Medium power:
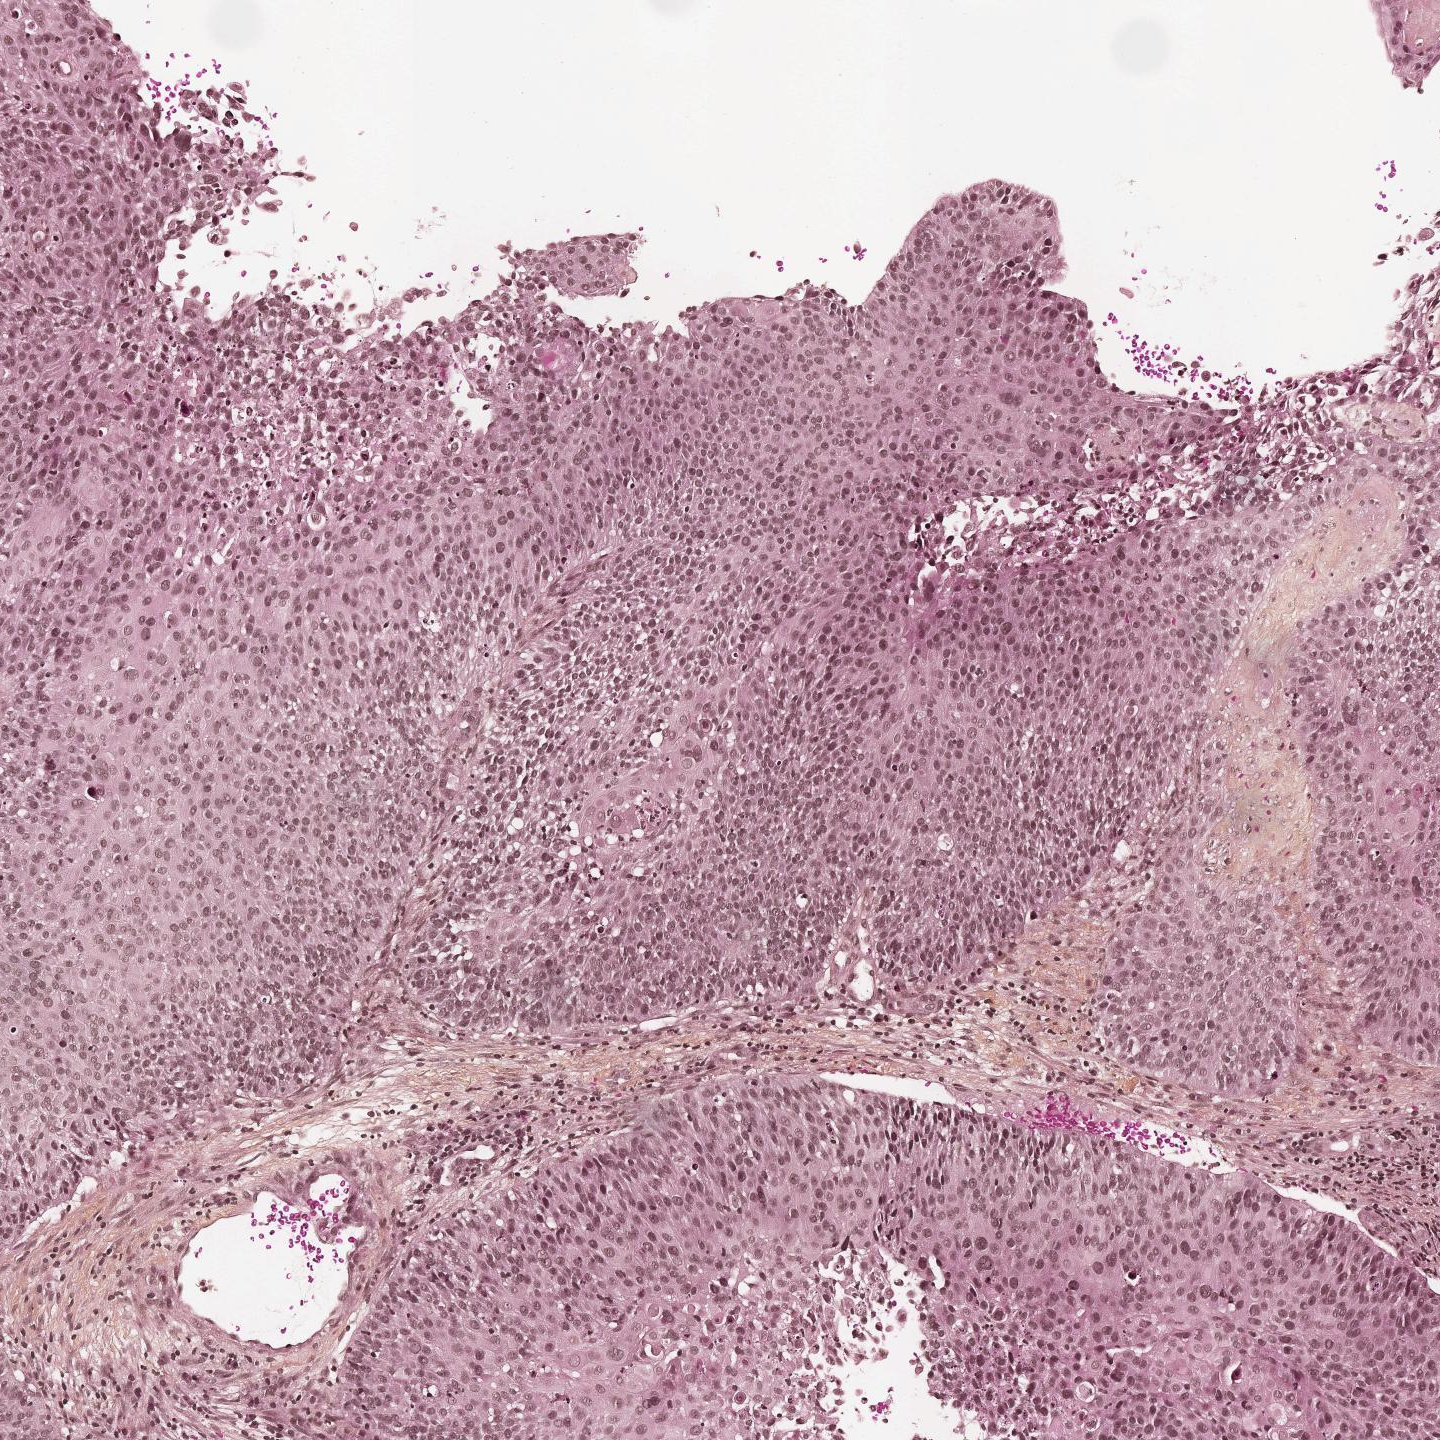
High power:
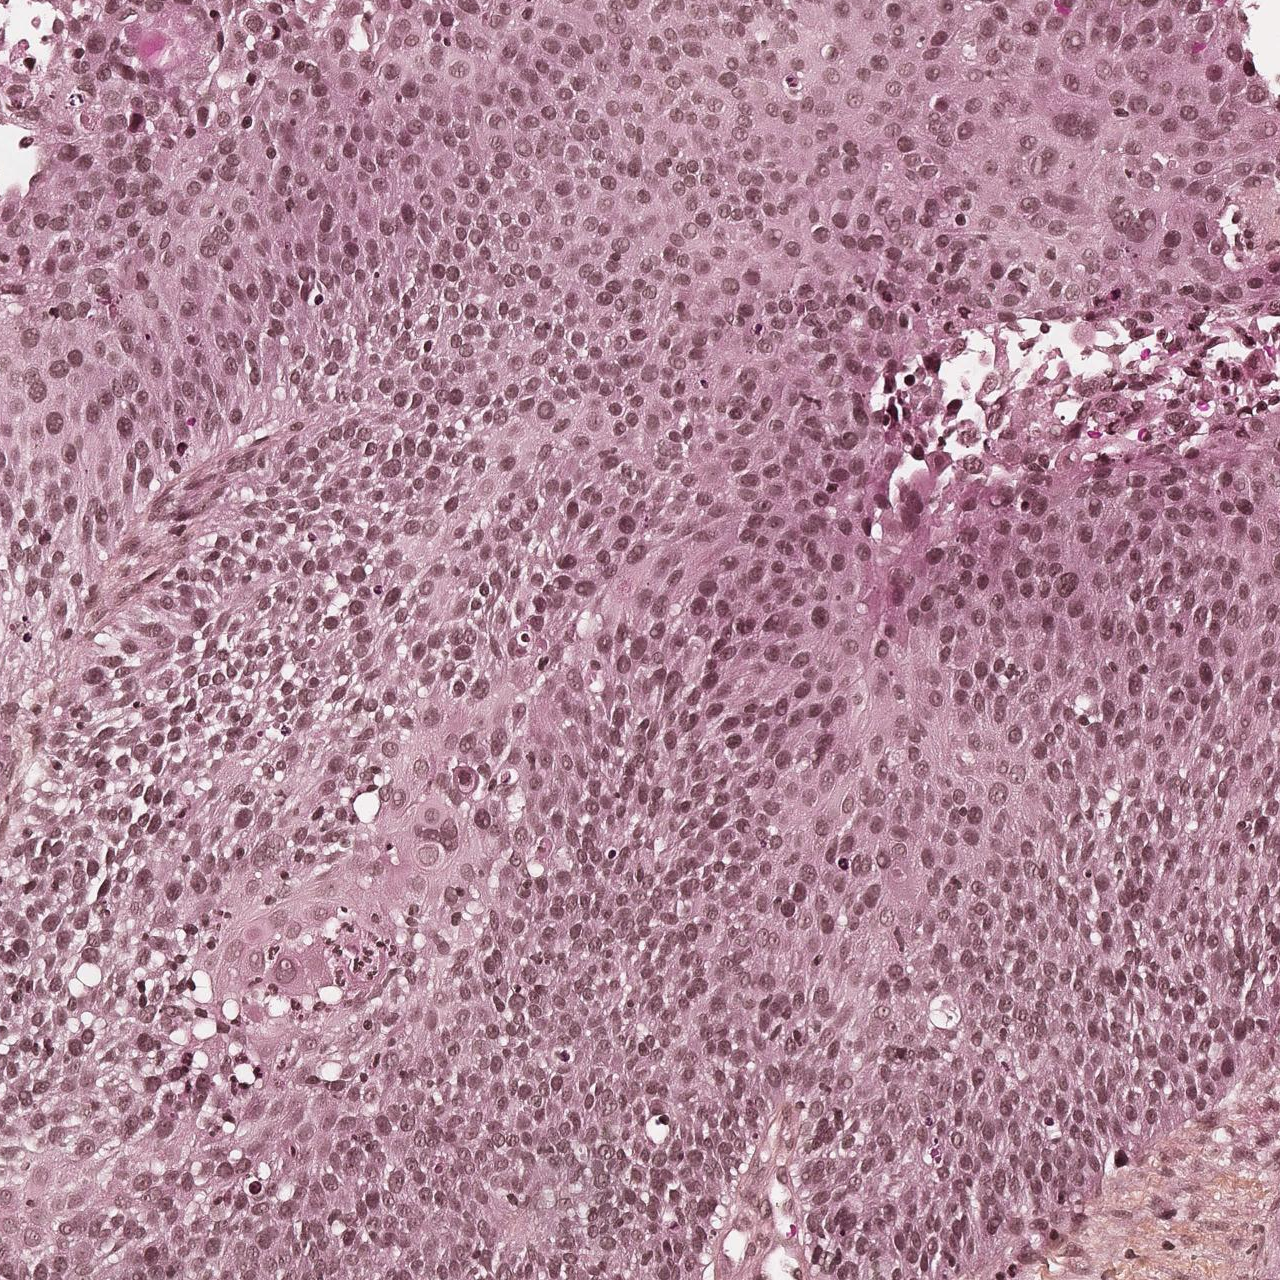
Cervical biopsy.
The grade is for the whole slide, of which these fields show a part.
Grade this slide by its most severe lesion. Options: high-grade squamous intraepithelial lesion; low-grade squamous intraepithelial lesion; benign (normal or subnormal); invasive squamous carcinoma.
Invasive squamous carcinoma.